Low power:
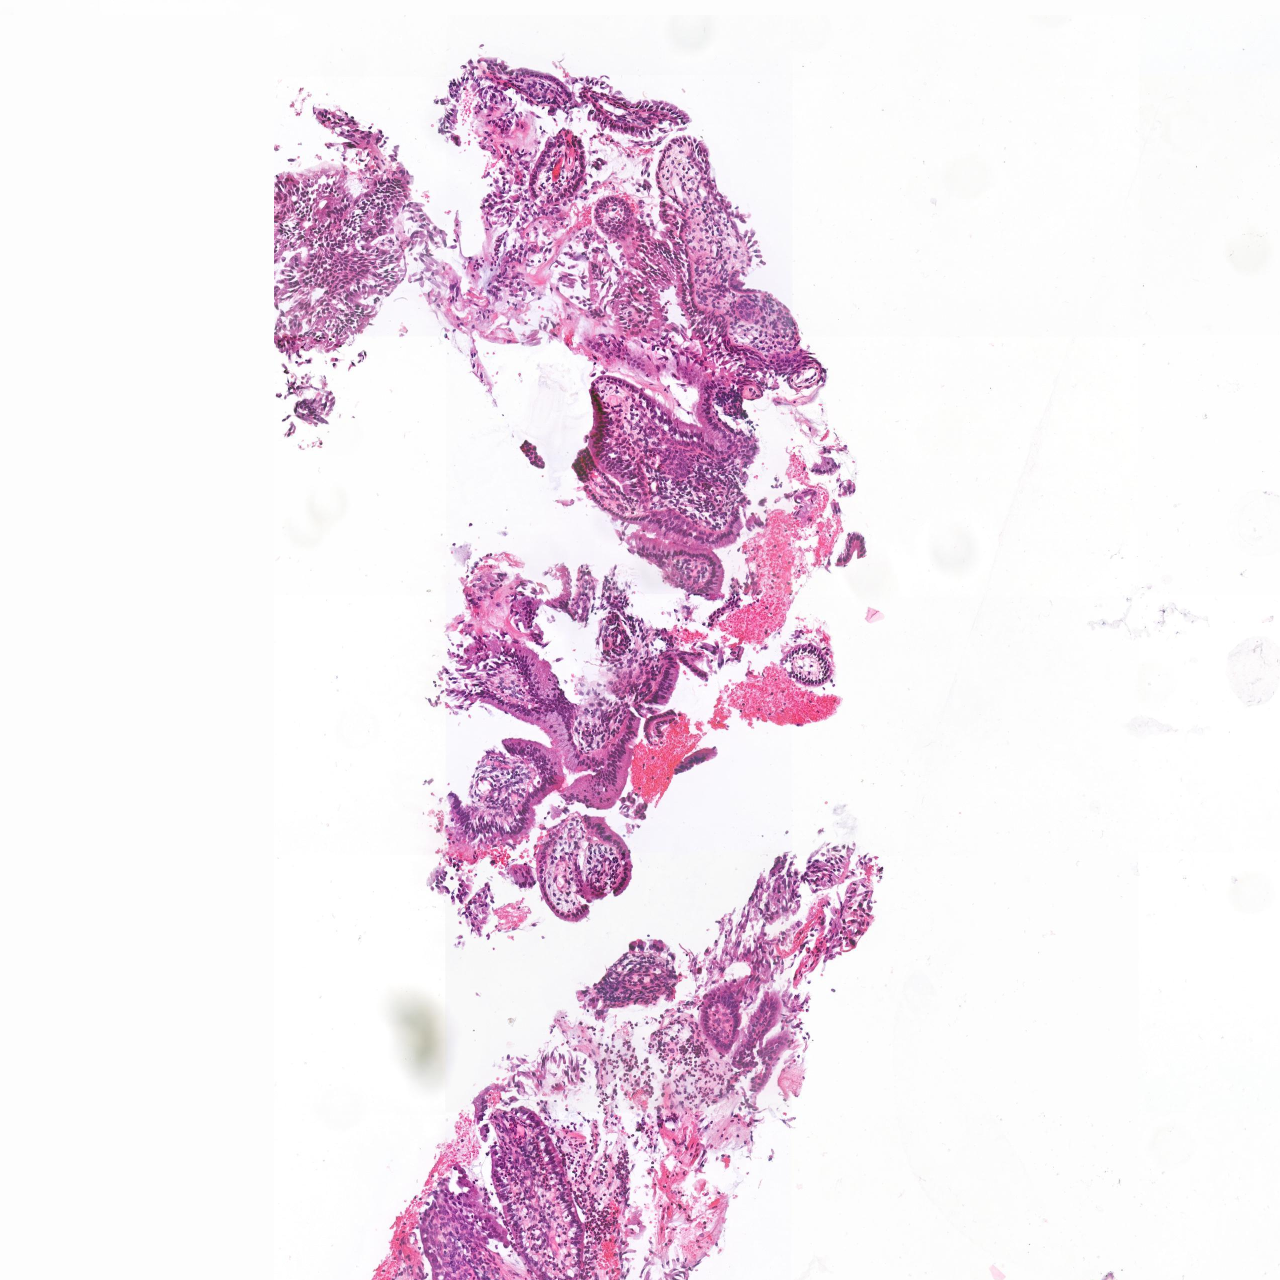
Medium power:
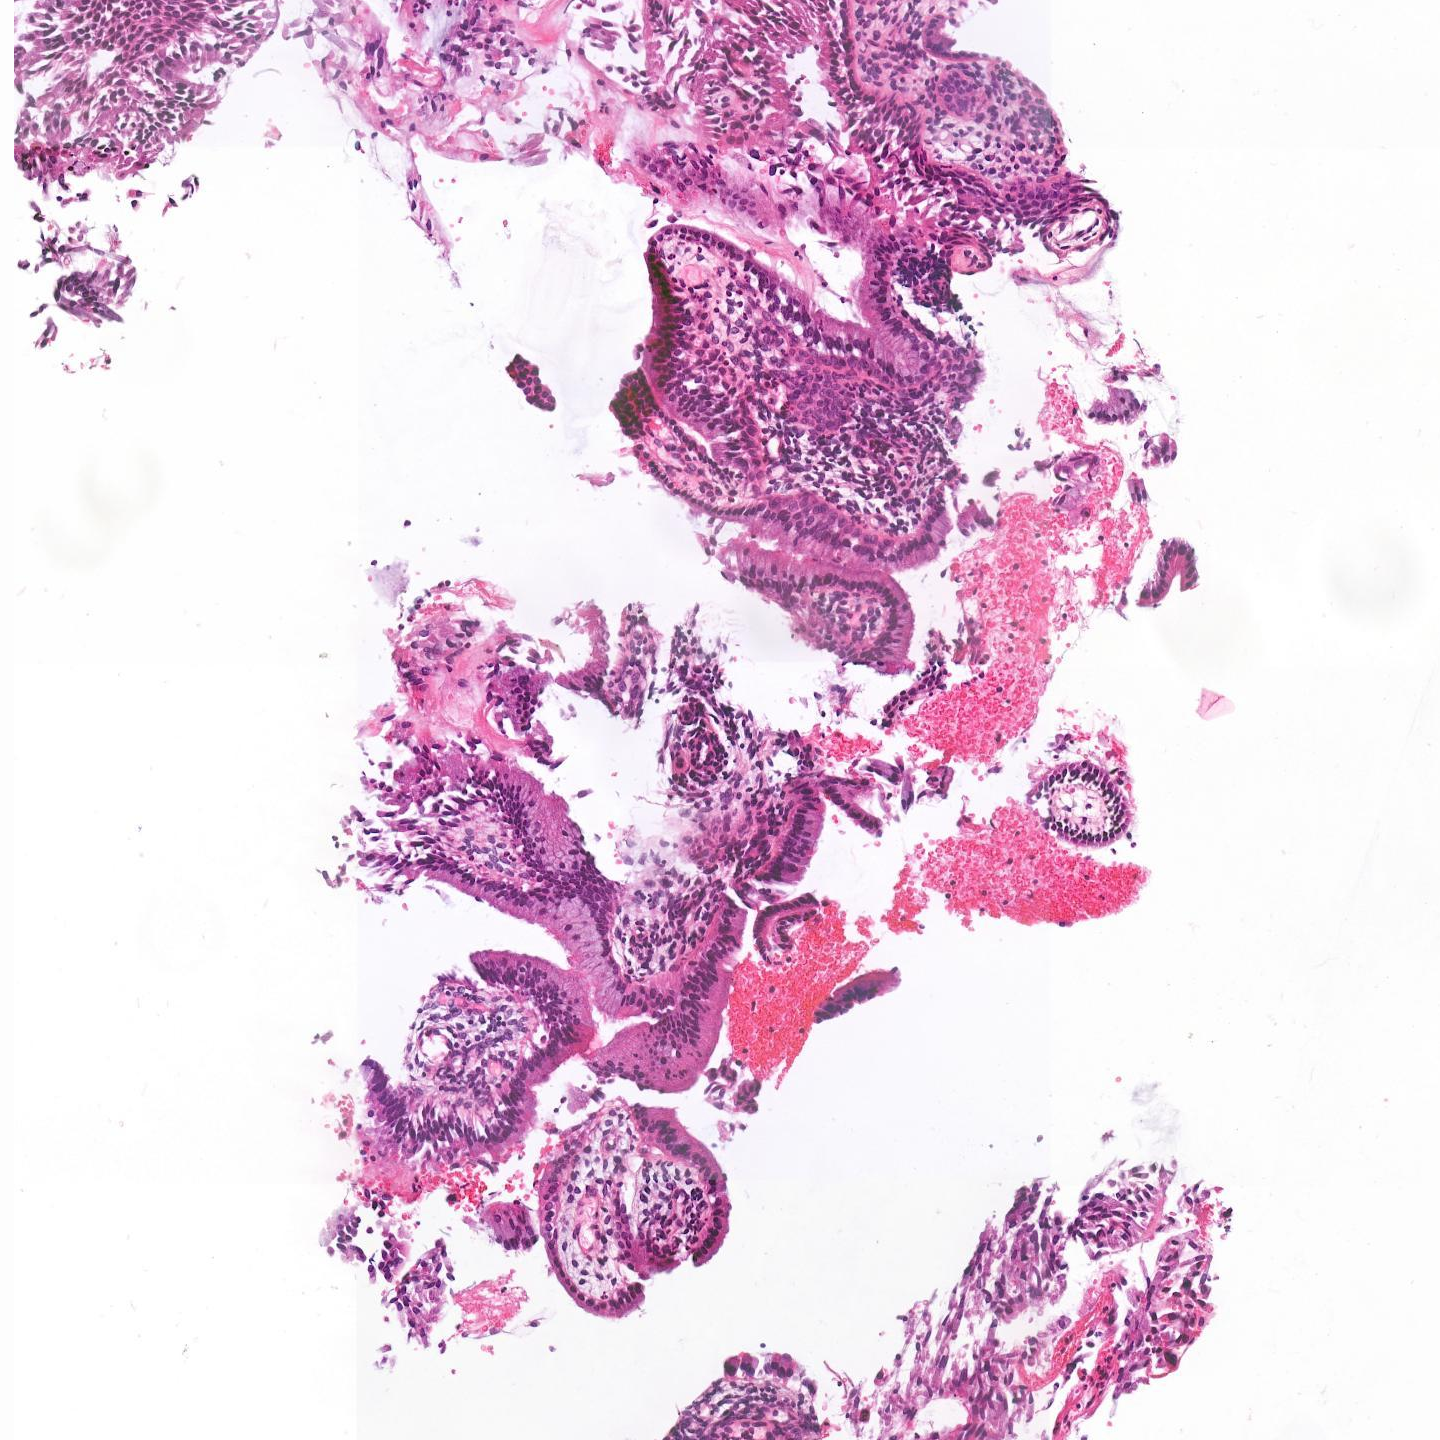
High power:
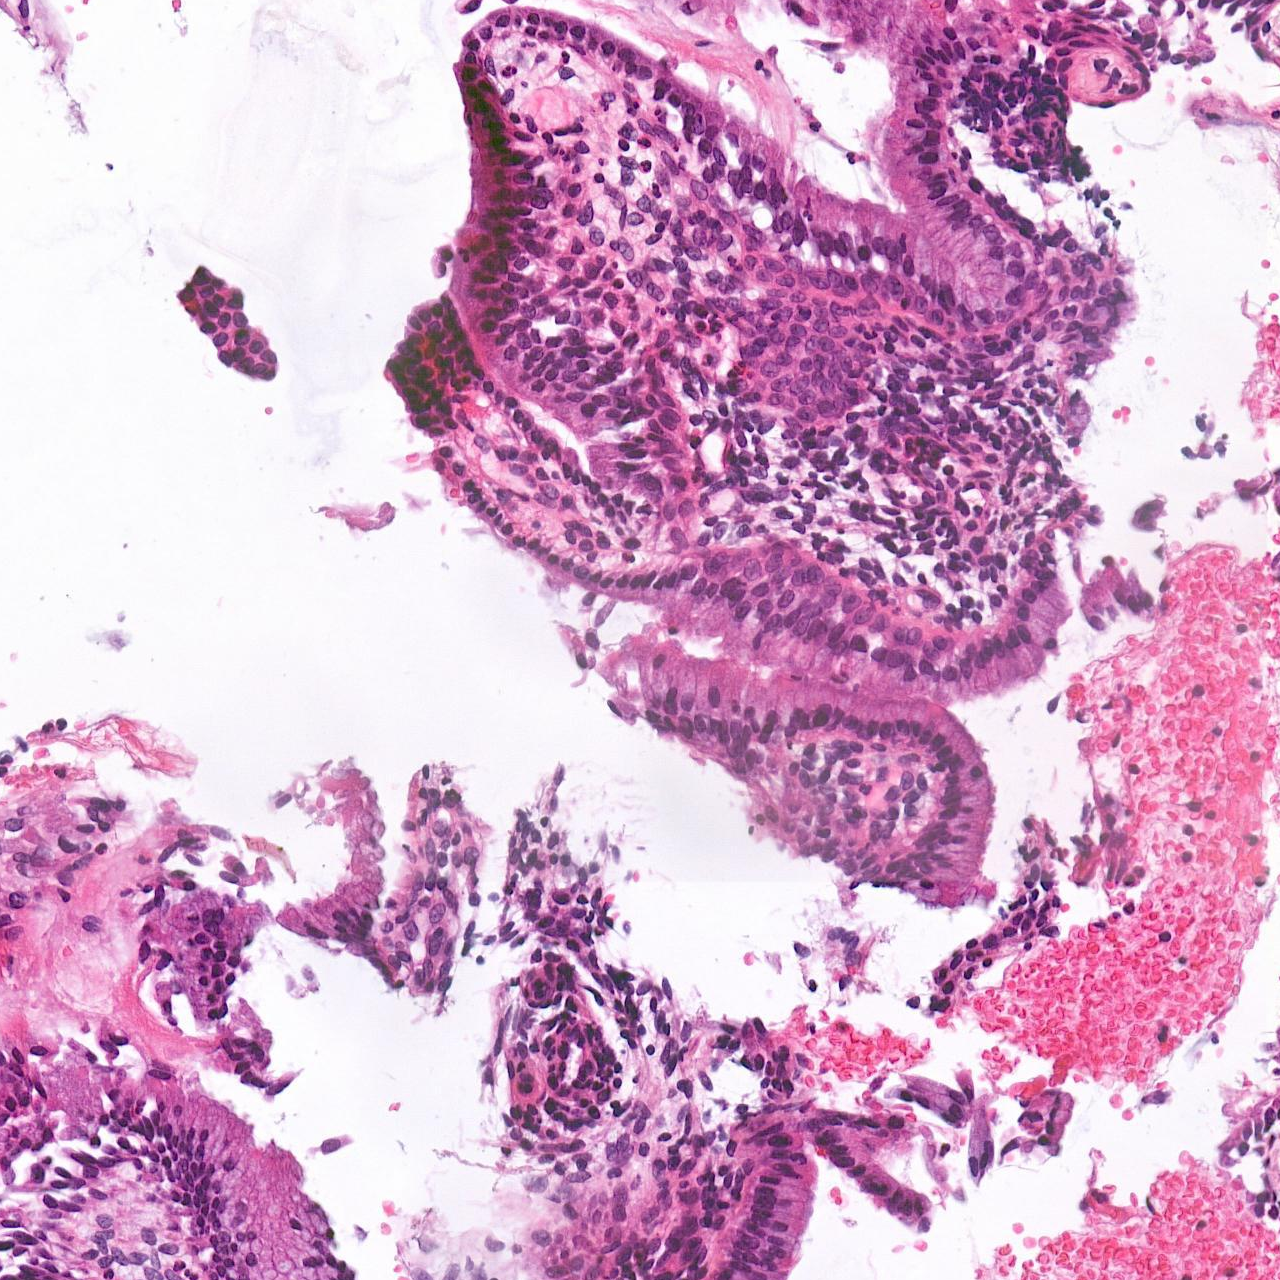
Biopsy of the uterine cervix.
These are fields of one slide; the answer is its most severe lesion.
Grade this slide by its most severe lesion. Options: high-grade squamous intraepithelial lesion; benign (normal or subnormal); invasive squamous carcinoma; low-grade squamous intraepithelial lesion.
Benign (normal or subnormal).